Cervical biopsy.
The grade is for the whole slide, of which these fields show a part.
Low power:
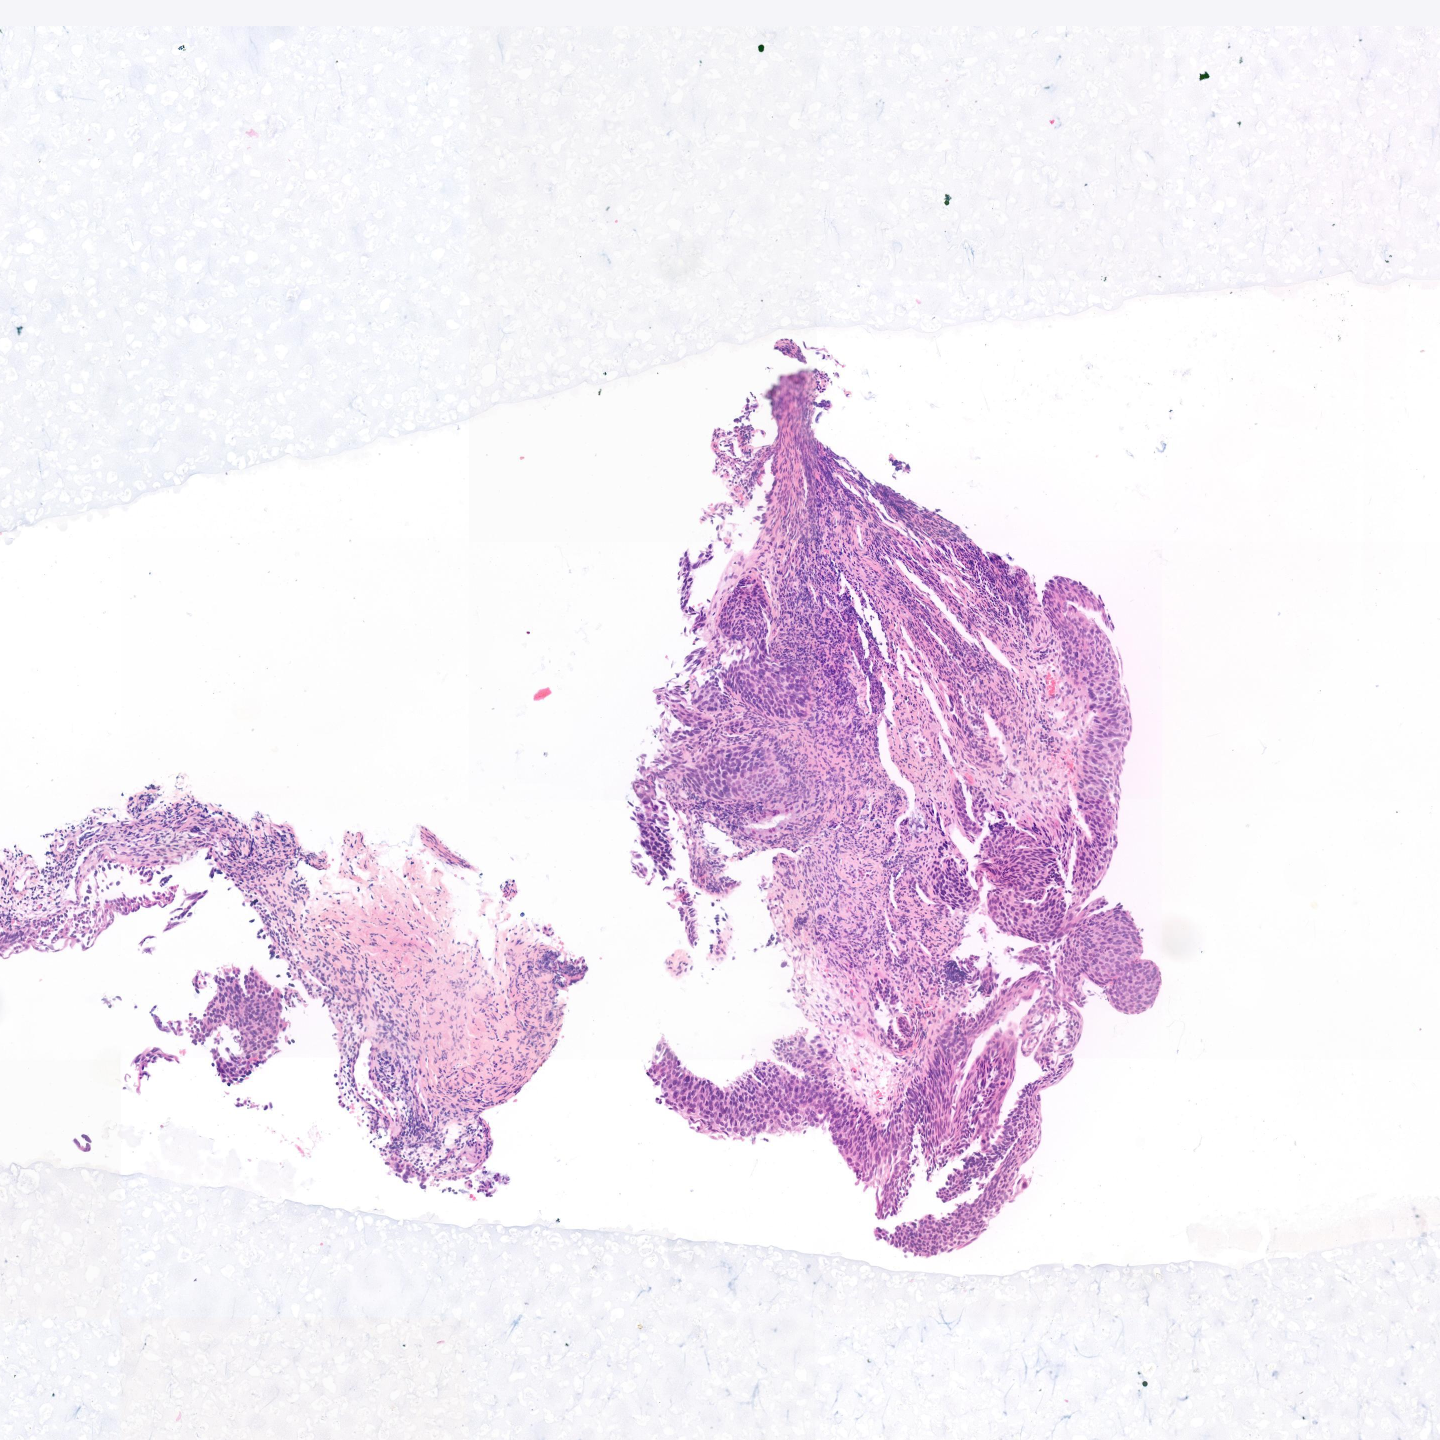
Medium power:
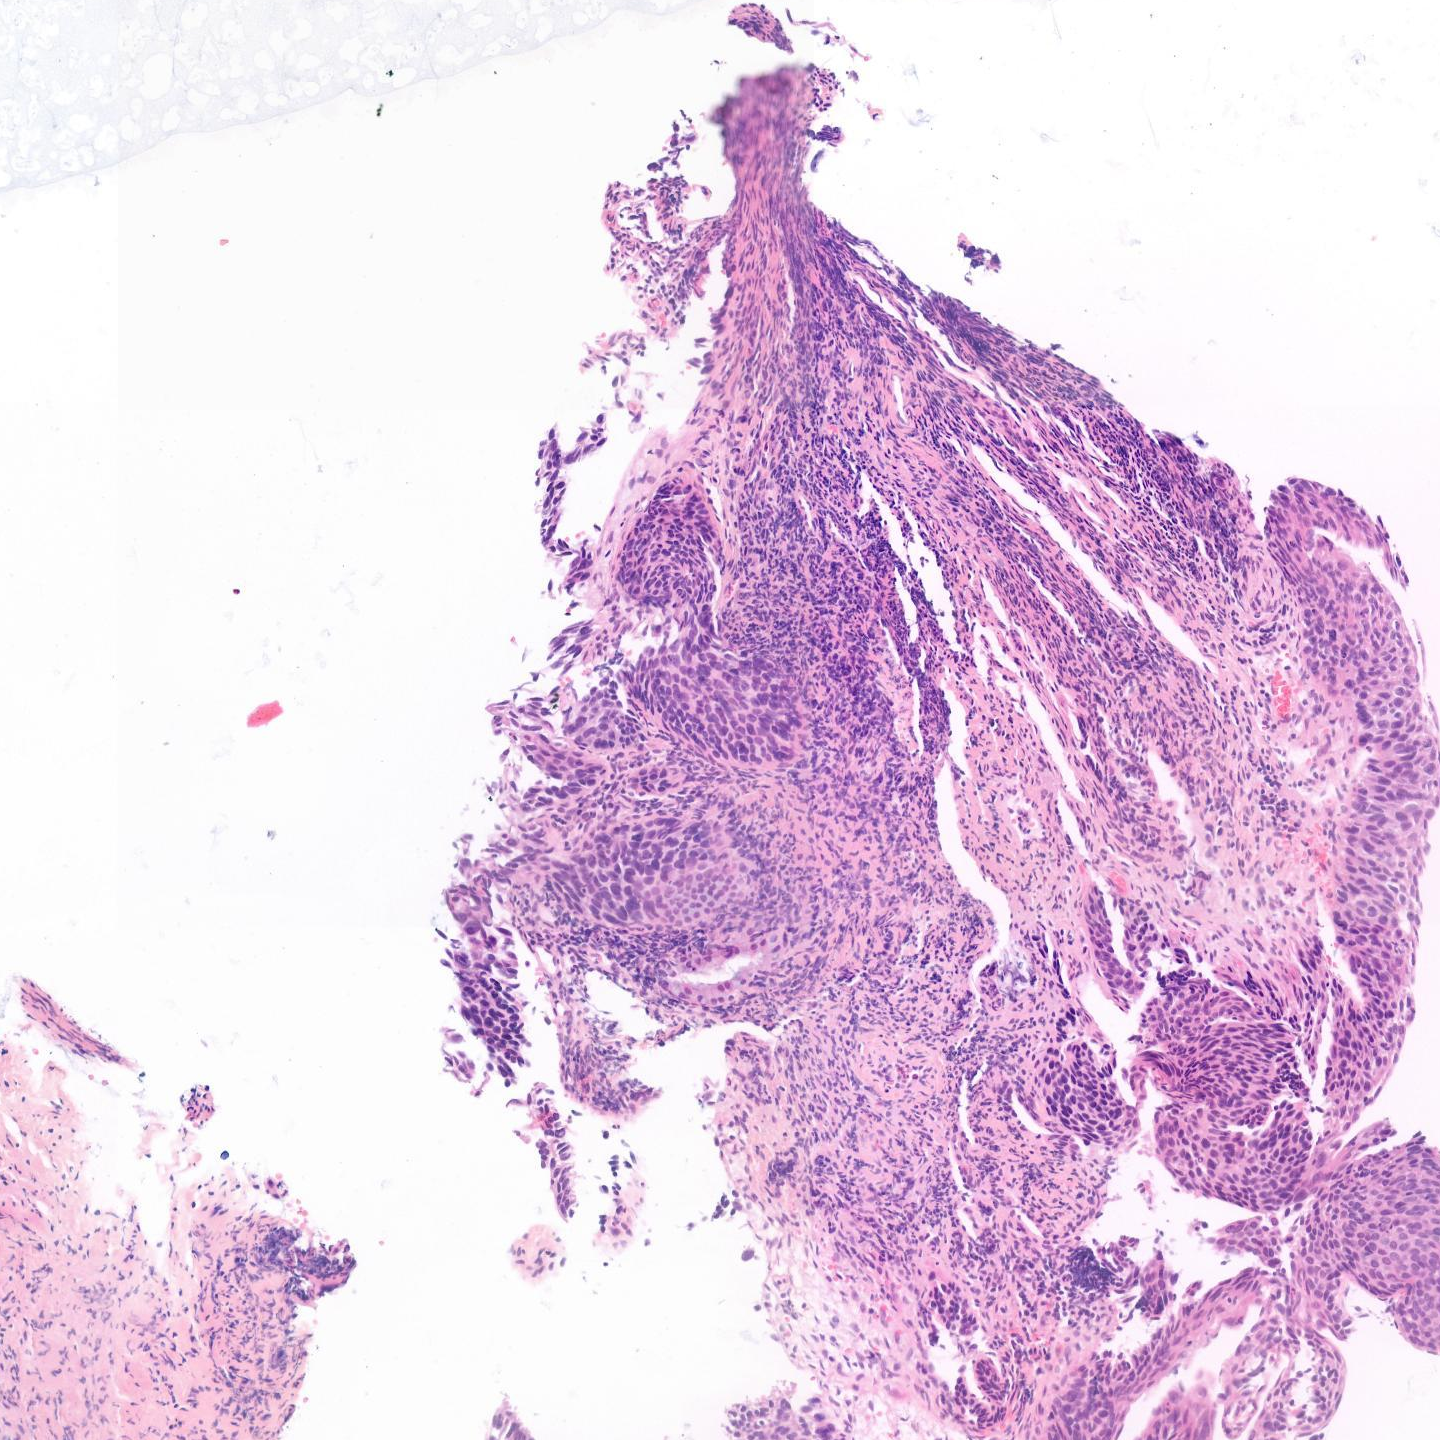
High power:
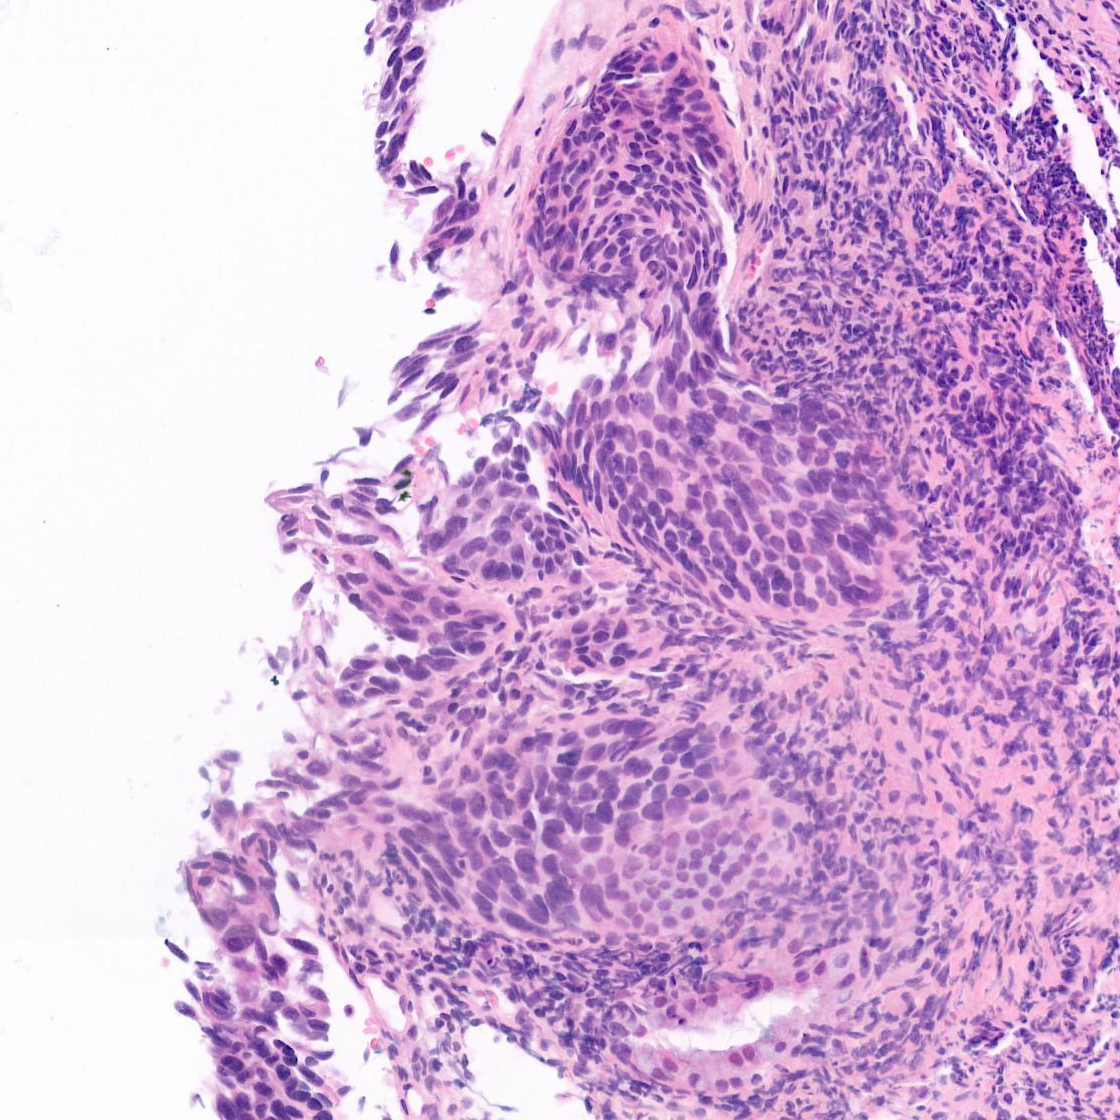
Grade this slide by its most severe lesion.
Slide grade: HSIL (high-grade squamous intraepithelial lesion).